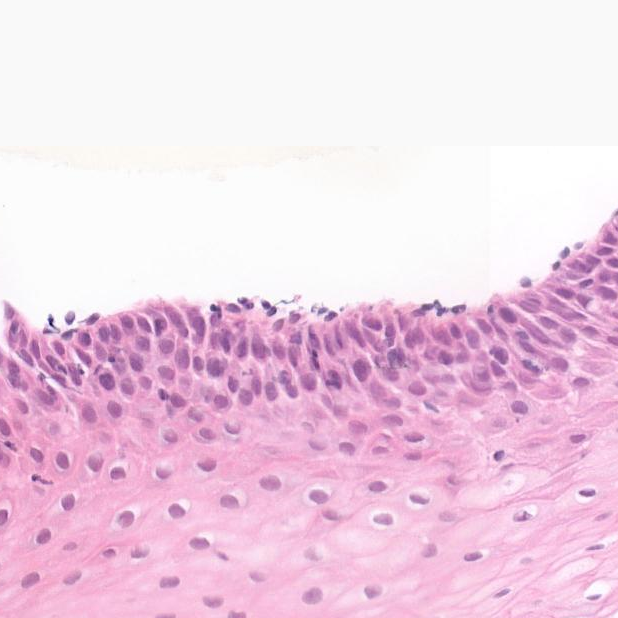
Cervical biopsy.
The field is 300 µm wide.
Benign.